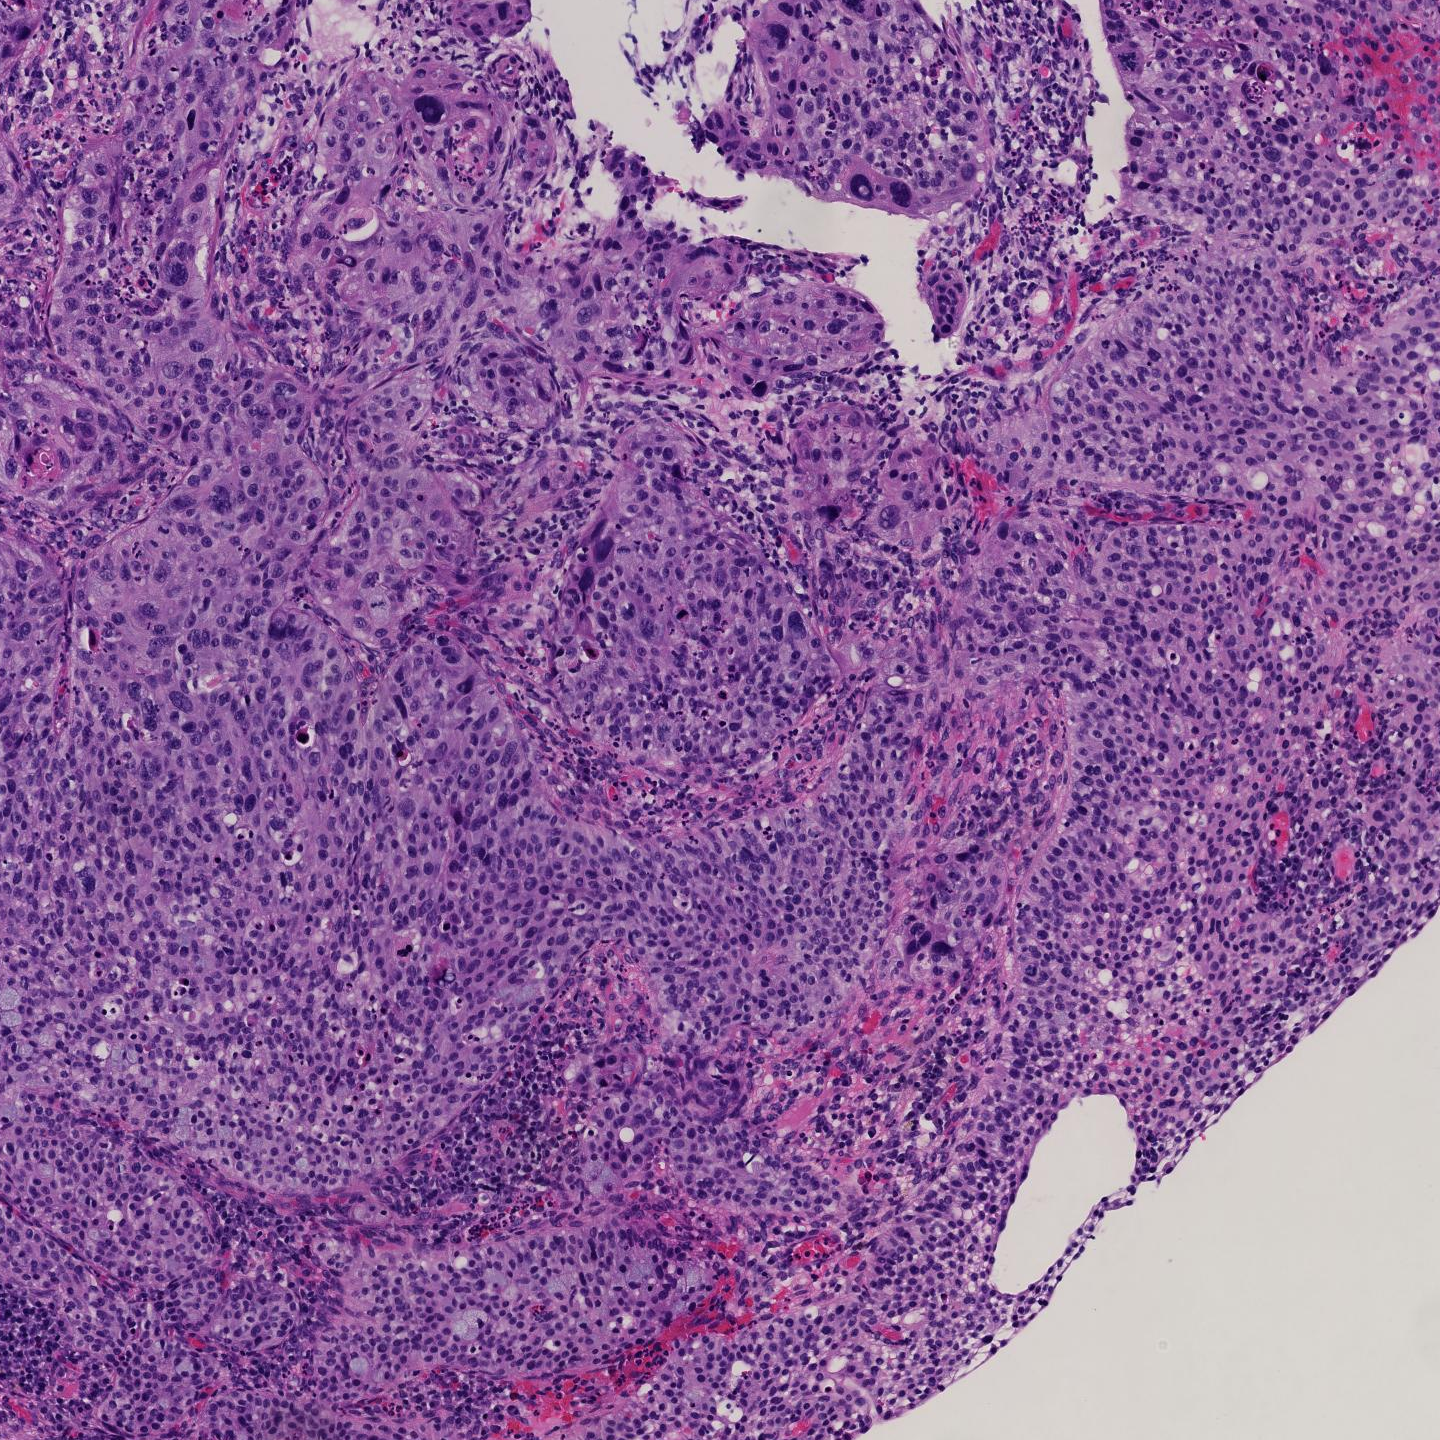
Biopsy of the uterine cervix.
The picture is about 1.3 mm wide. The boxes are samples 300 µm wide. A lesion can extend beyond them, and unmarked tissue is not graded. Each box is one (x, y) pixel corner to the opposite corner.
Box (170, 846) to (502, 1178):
Invasive cancer (squamous carcinoma).
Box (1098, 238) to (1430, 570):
Invasive cancer (squamous carcinoma).